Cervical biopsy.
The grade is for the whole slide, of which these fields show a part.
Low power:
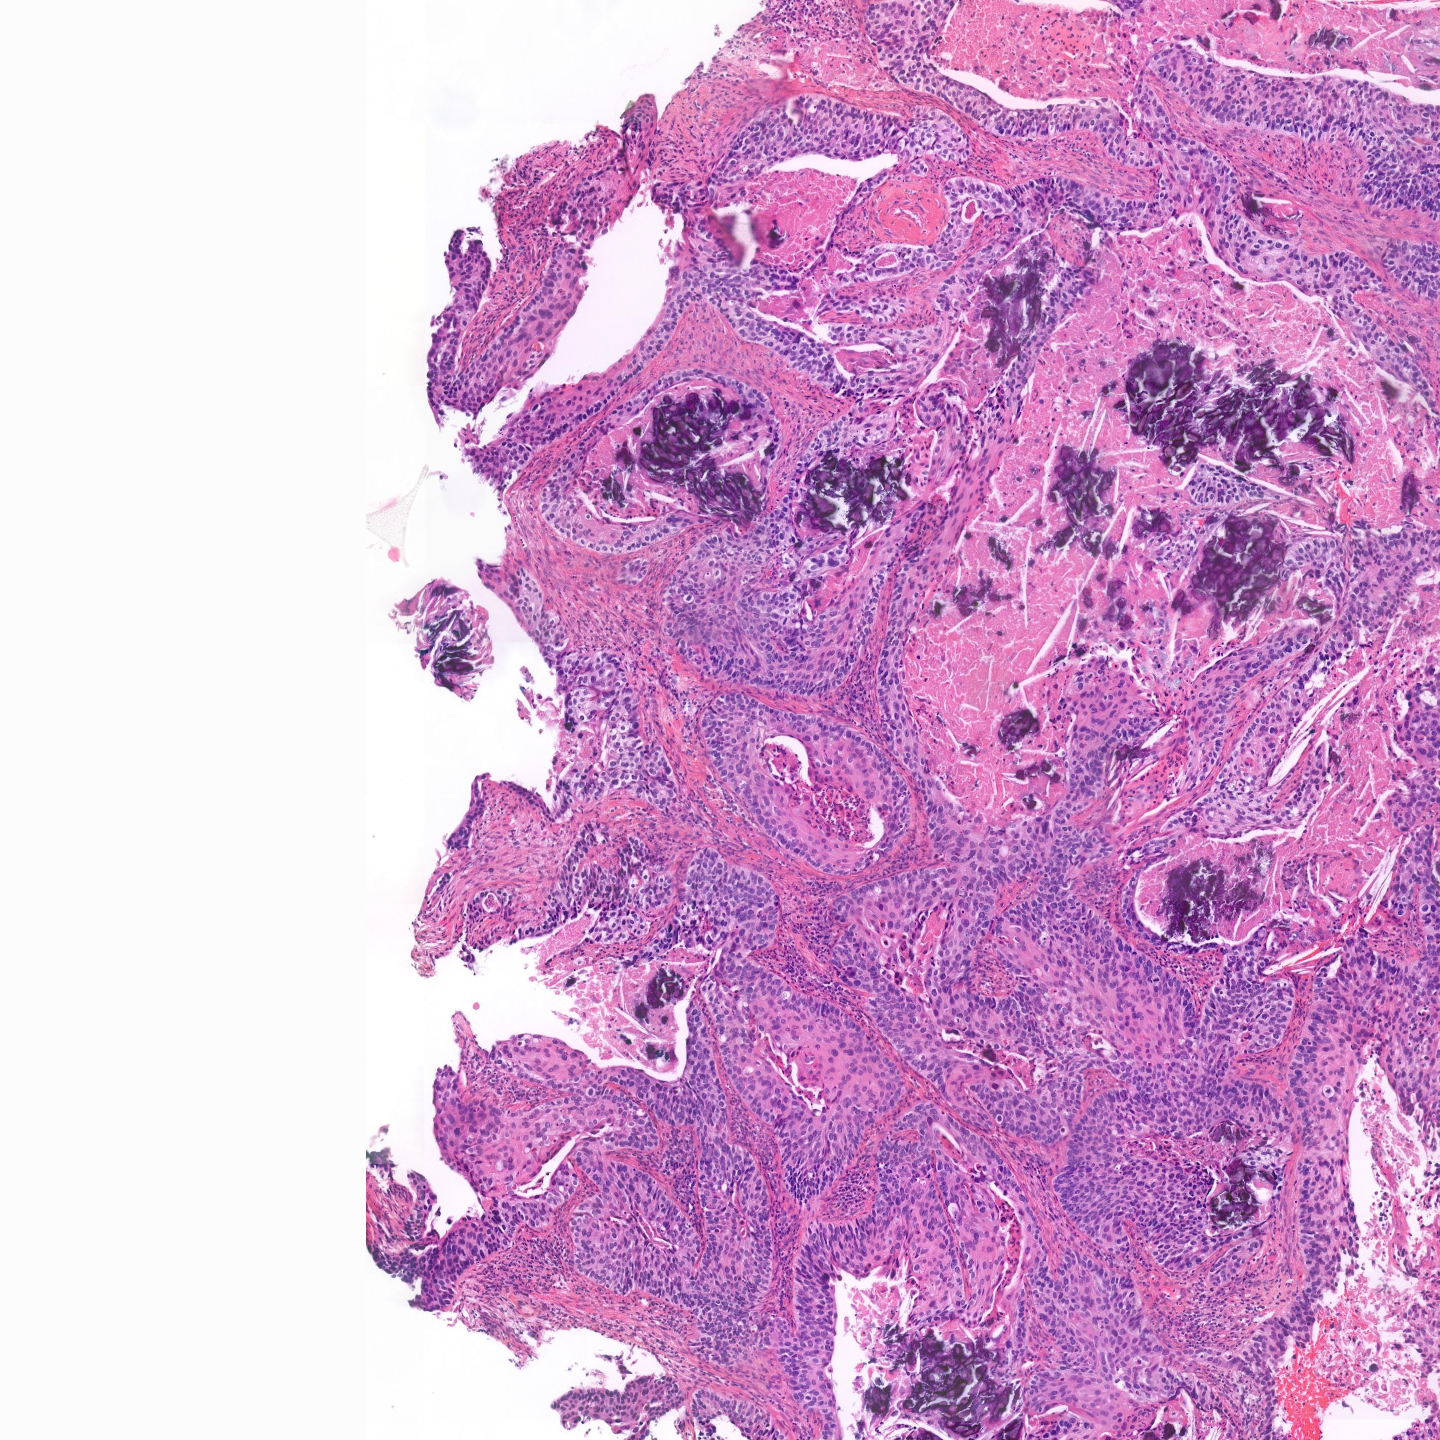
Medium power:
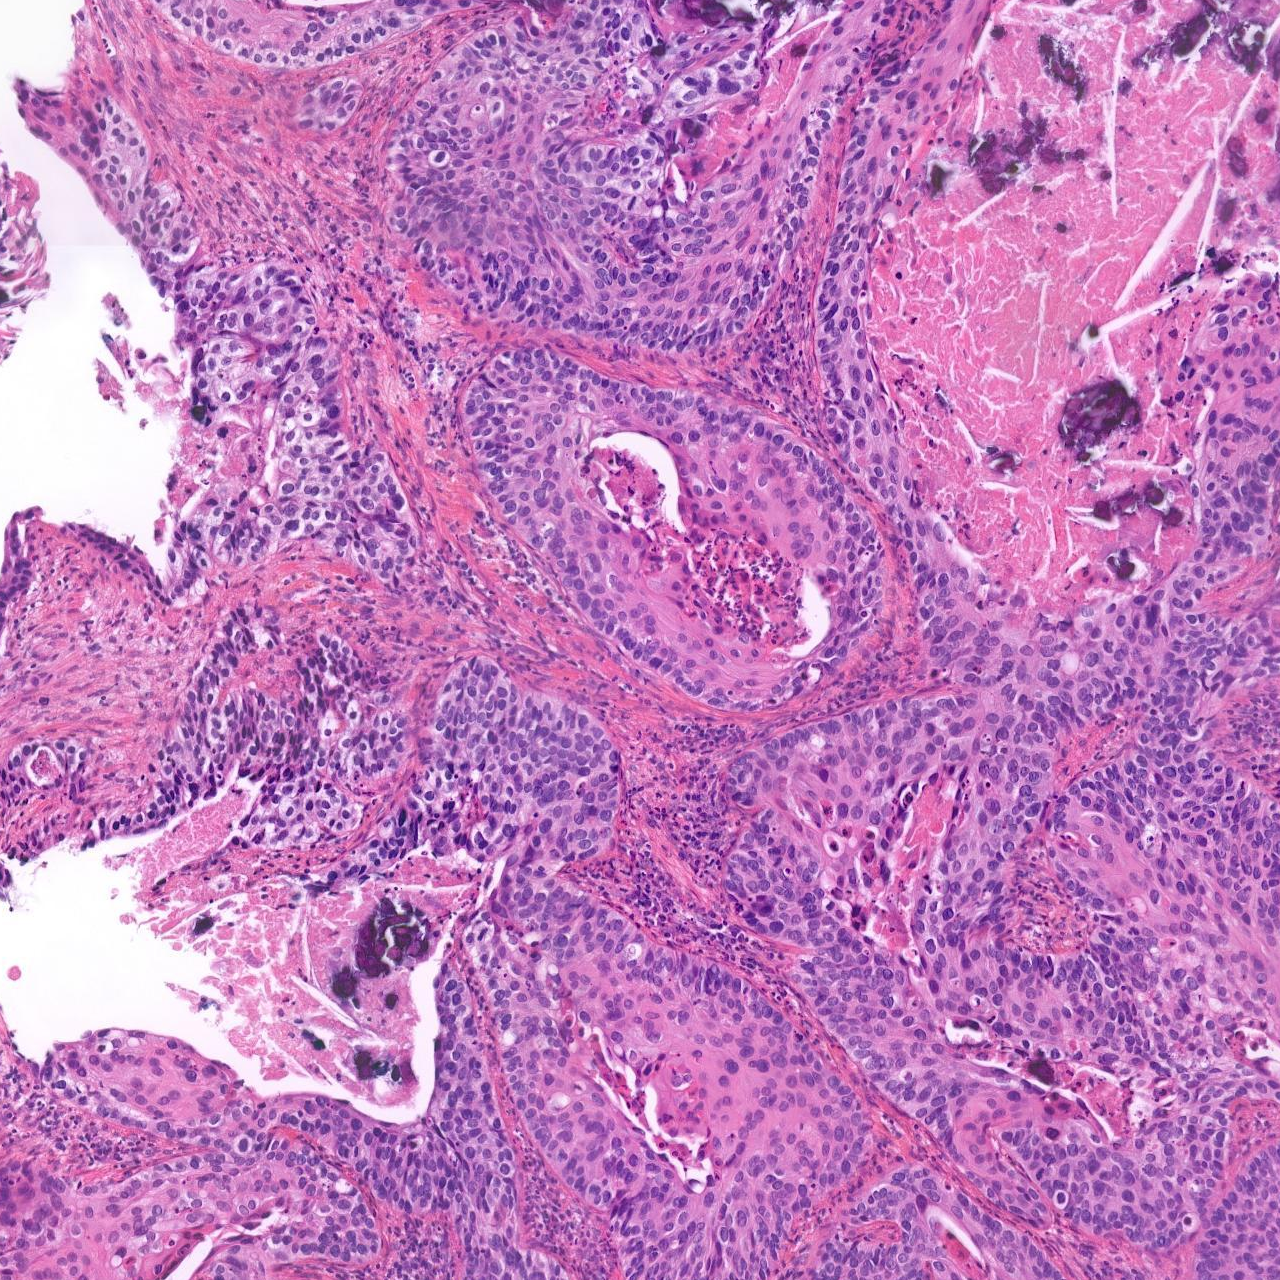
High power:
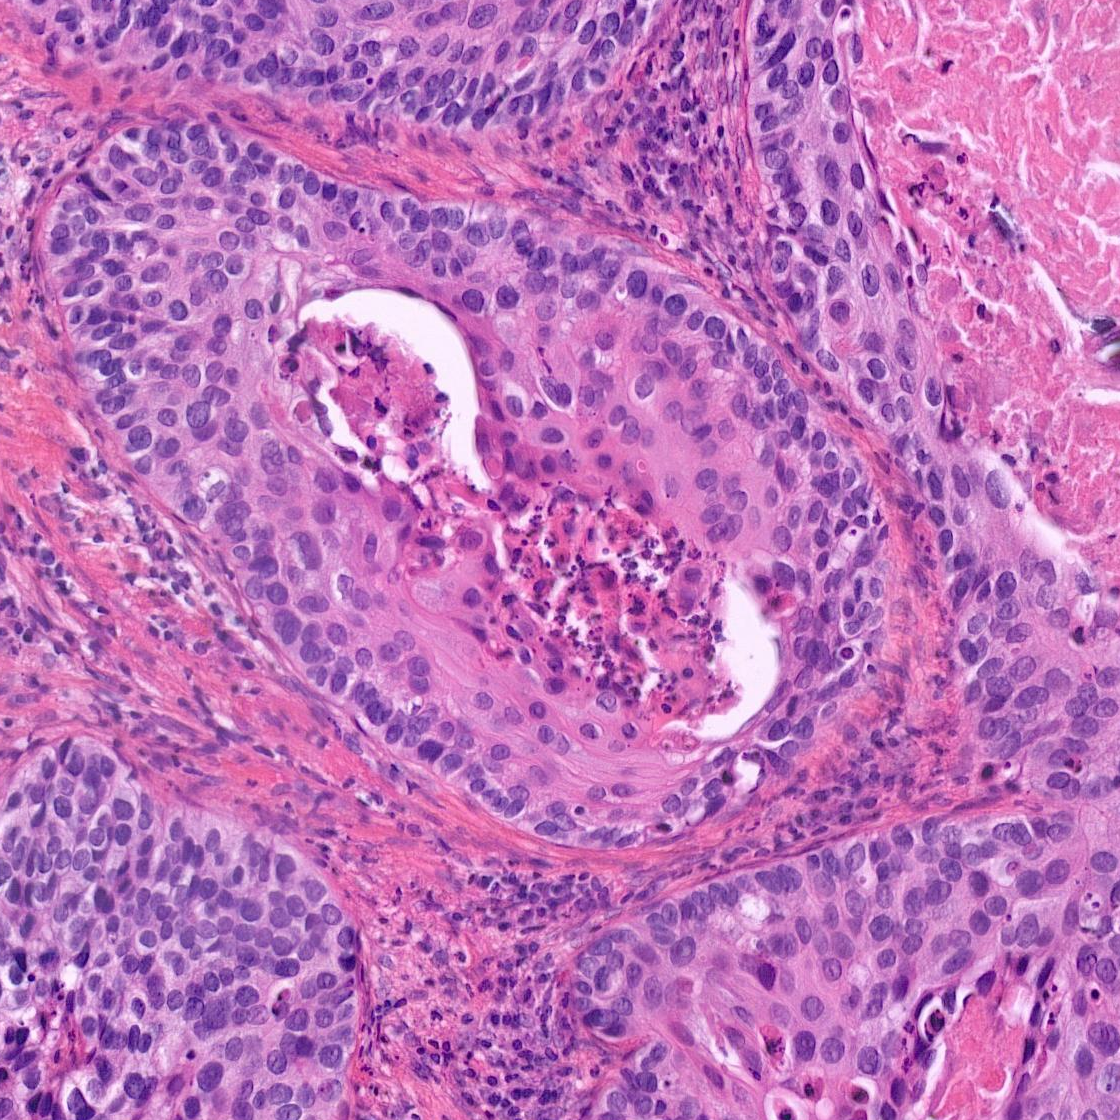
Invasive squamous carcinoma.